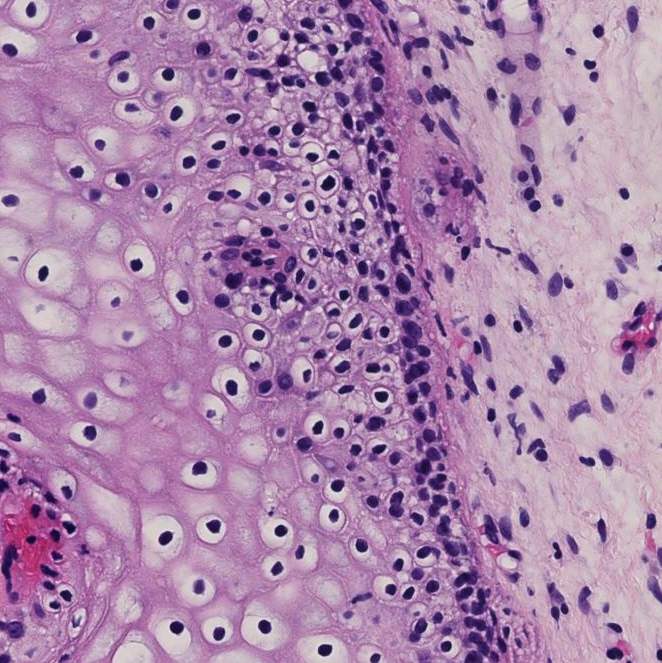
Biopsy of the uterine cervix.
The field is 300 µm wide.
Benign.